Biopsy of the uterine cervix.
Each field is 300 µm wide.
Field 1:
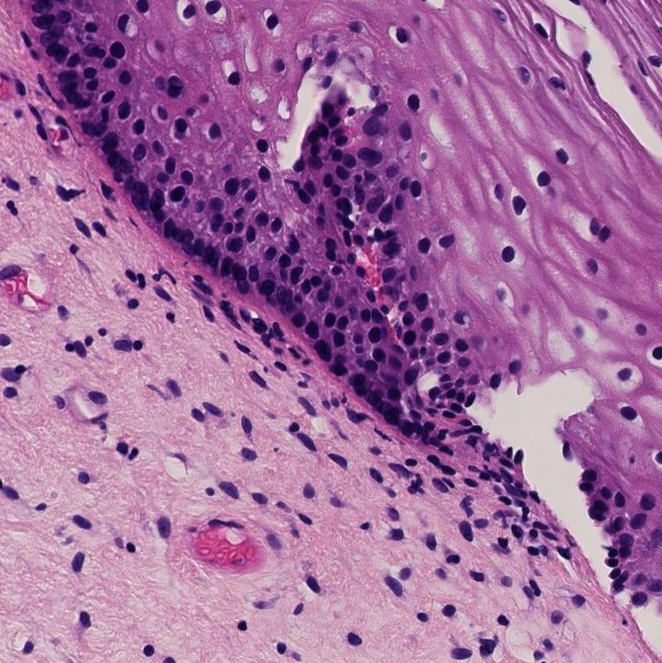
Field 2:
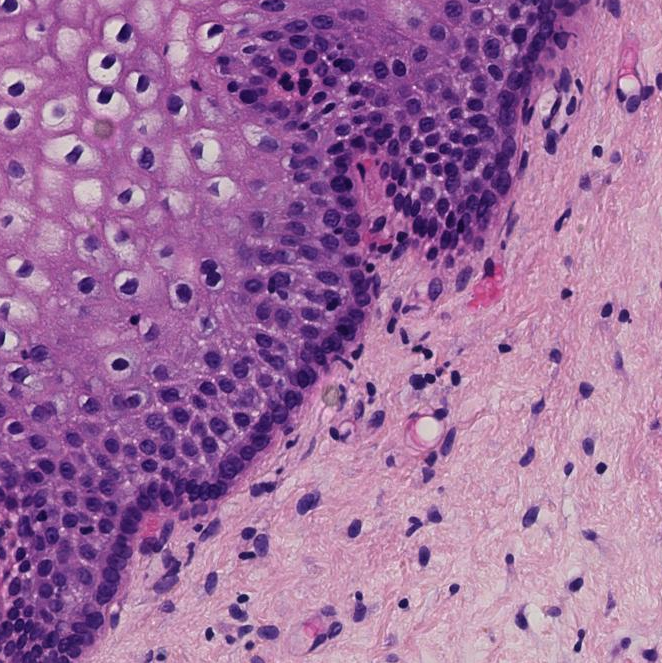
Field 1: benign.
Field 2: benign.